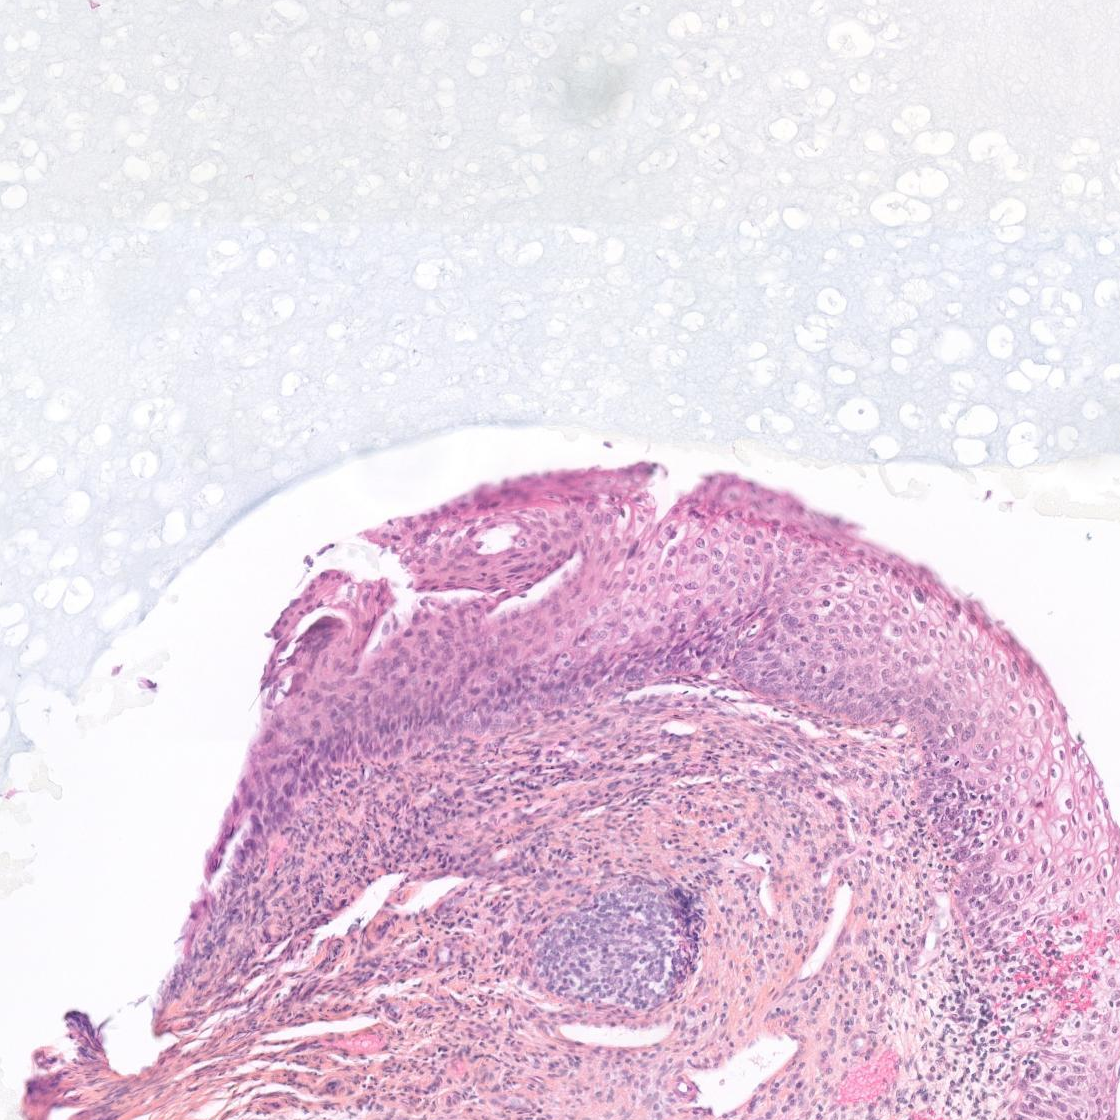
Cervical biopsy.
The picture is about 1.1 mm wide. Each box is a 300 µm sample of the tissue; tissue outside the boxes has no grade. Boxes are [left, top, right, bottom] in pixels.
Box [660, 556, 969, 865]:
LSIL (low-grade squamous intraepithelial lesion).